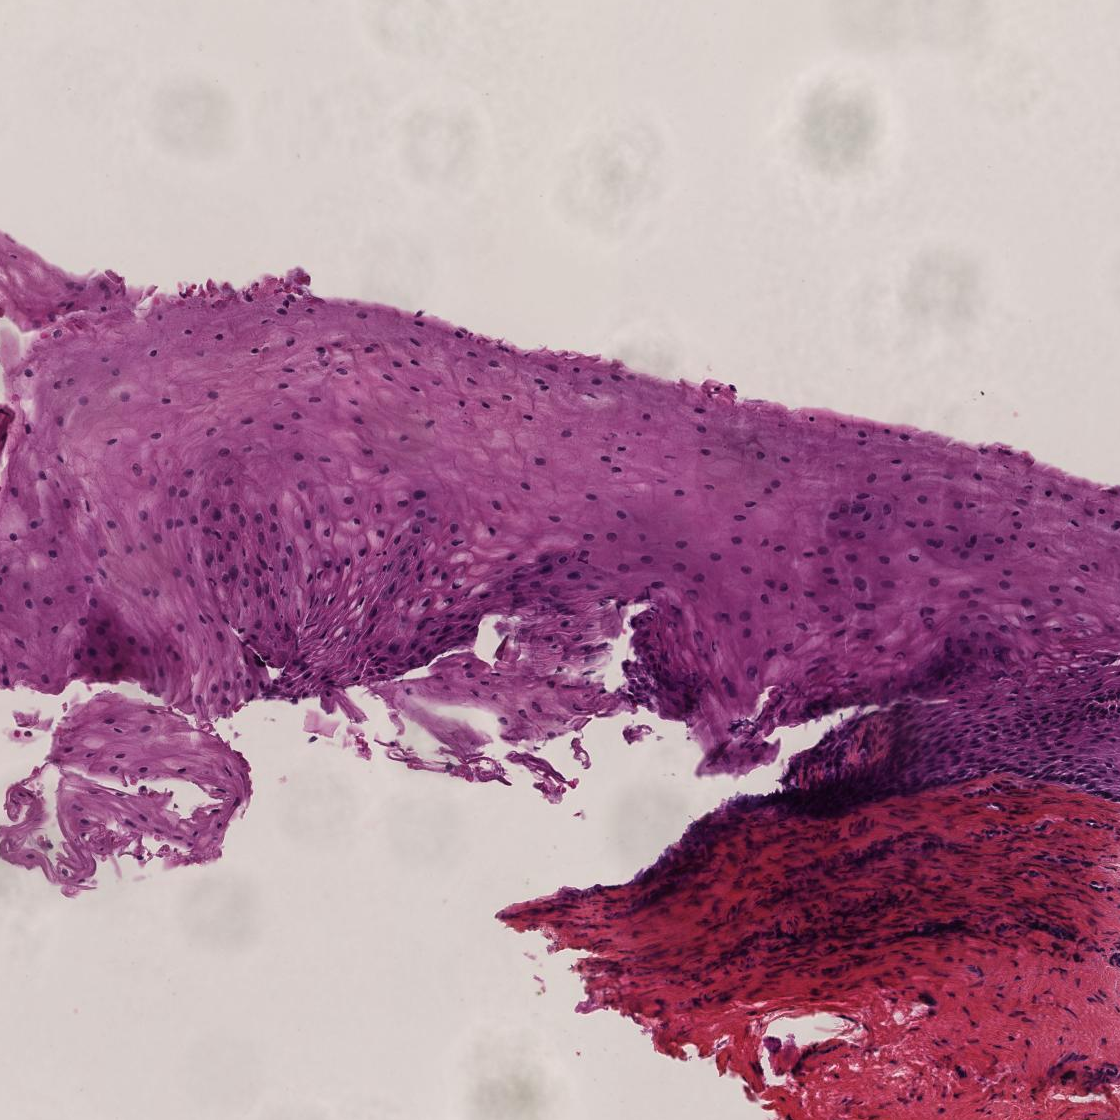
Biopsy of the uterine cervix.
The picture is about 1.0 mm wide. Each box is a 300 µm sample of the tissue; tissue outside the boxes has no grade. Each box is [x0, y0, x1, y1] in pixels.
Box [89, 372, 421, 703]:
Benign (normal or subnormal).
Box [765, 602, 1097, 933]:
Benign (normal or subnormal).